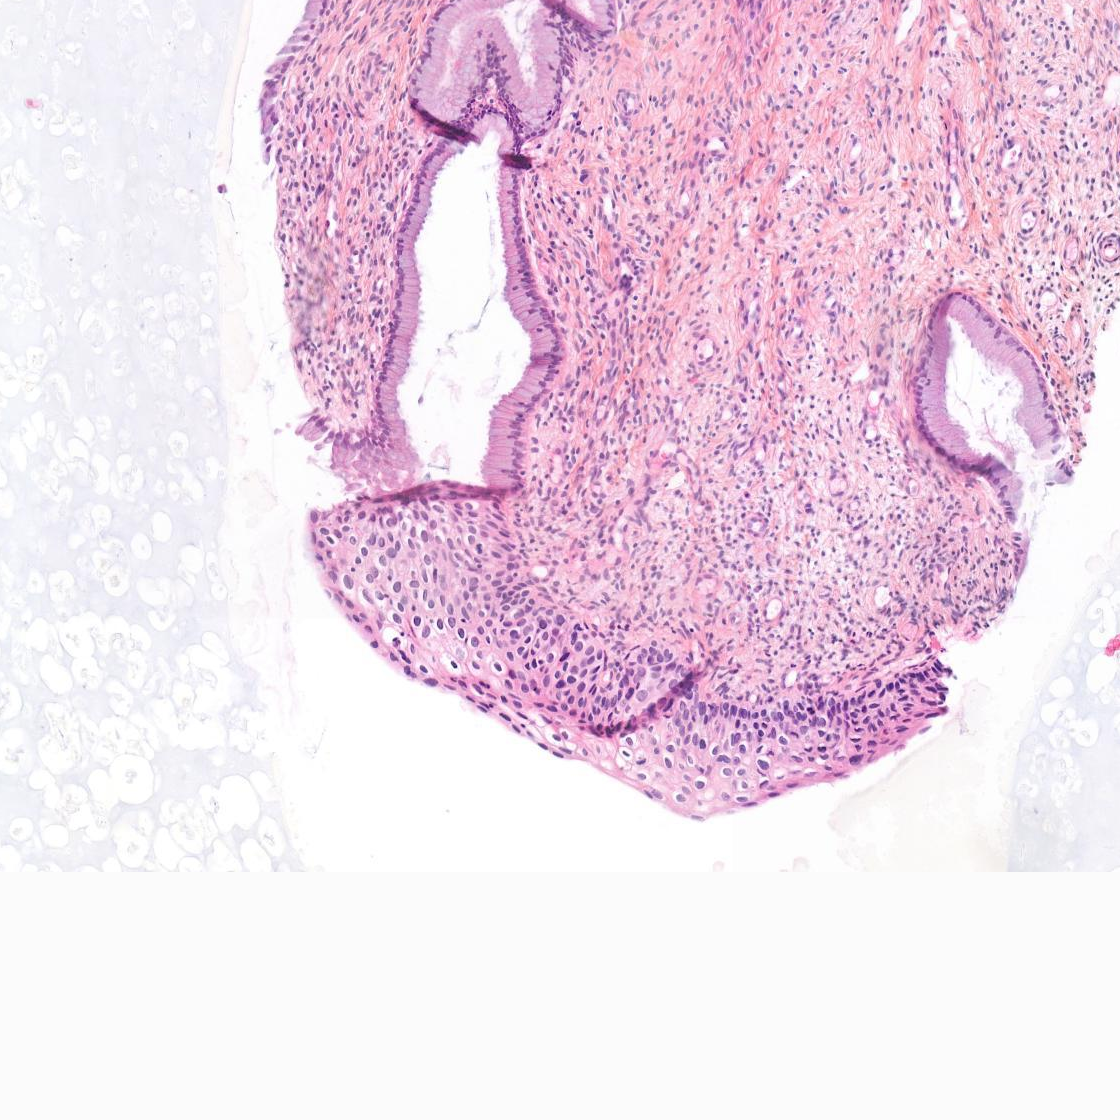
Cervical biopsy.
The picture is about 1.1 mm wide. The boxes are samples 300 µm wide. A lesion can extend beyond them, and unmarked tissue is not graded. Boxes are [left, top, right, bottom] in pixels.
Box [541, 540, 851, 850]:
Low-grade squamous intraepithelial lesion.
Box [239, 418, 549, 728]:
Low-grade squamous intraepithelial lesion.